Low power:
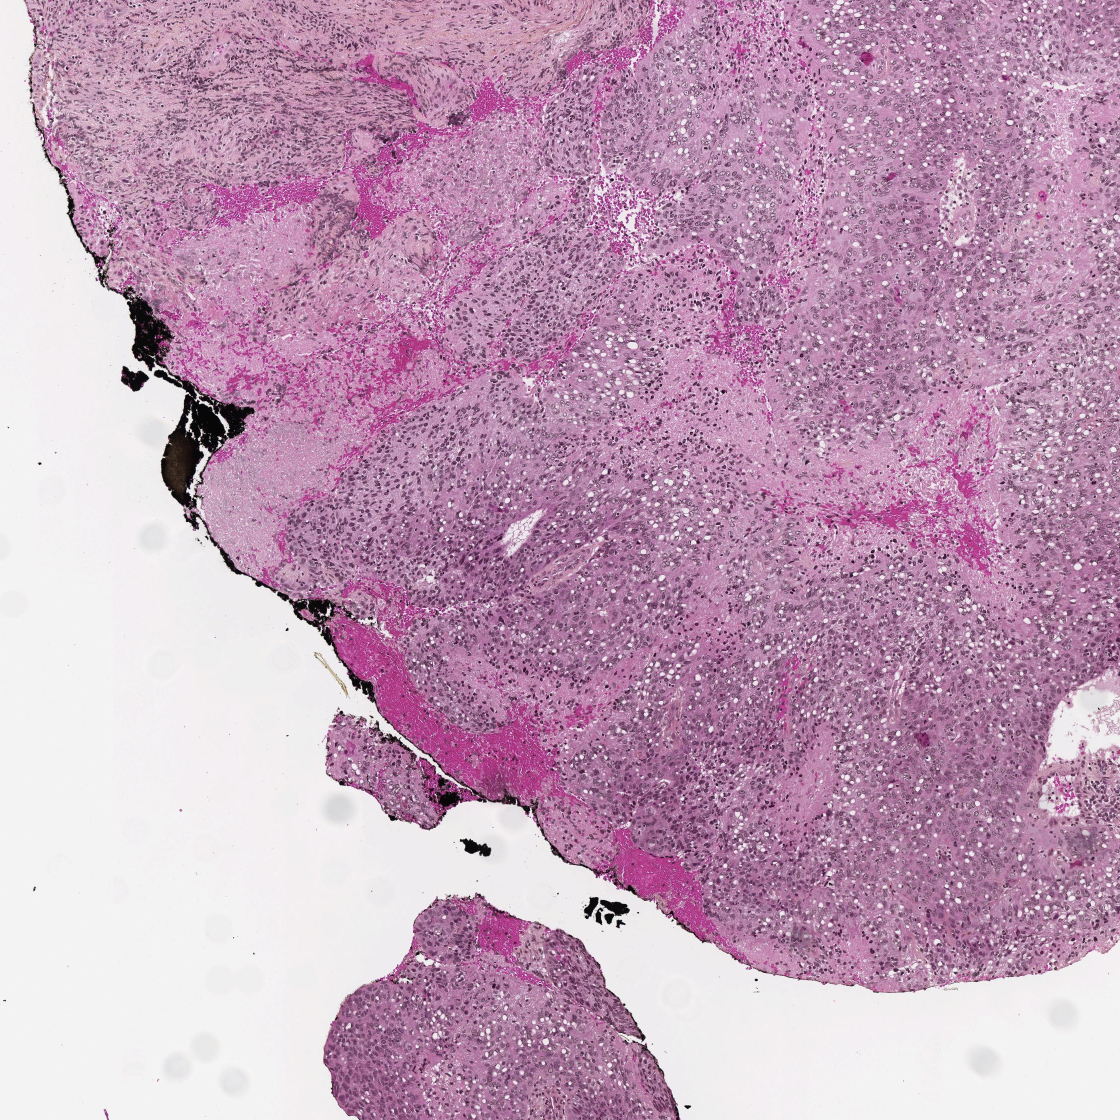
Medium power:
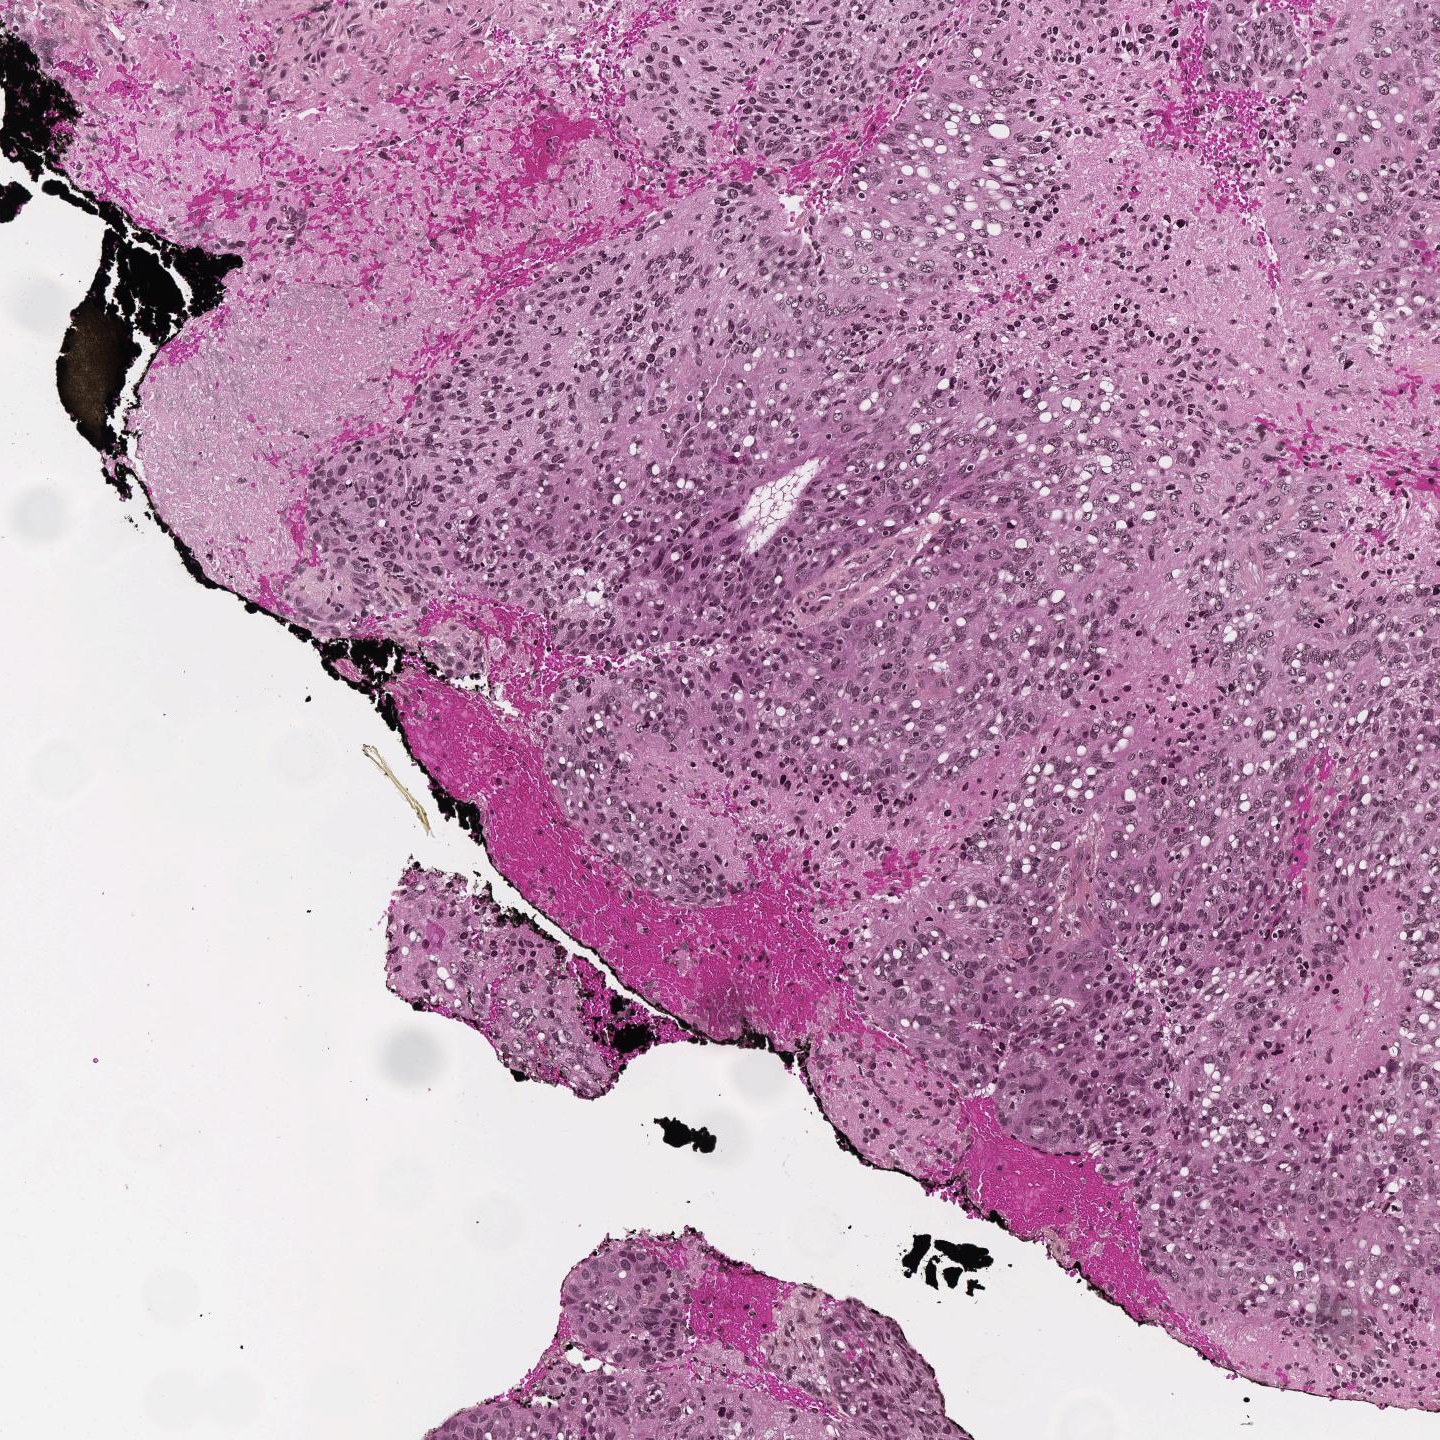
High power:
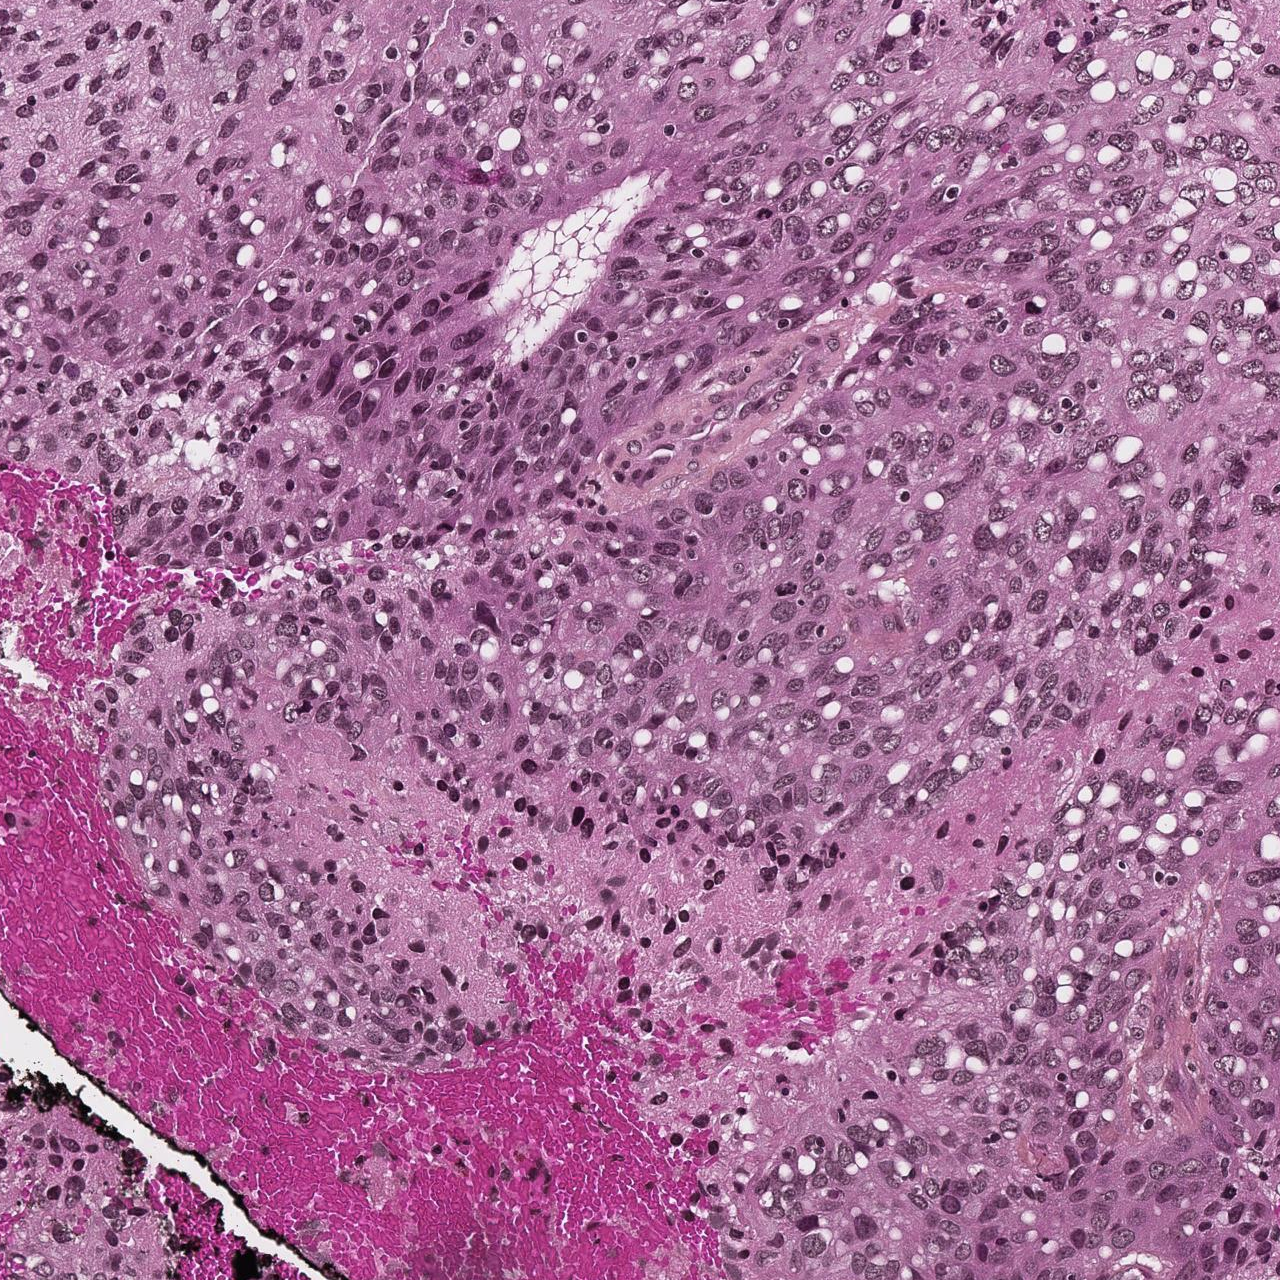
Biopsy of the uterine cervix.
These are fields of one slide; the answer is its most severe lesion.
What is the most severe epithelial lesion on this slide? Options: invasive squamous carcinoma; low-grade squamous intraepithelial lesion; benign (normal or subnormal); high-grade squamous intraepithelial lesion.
Invasive squamous carcinoma.